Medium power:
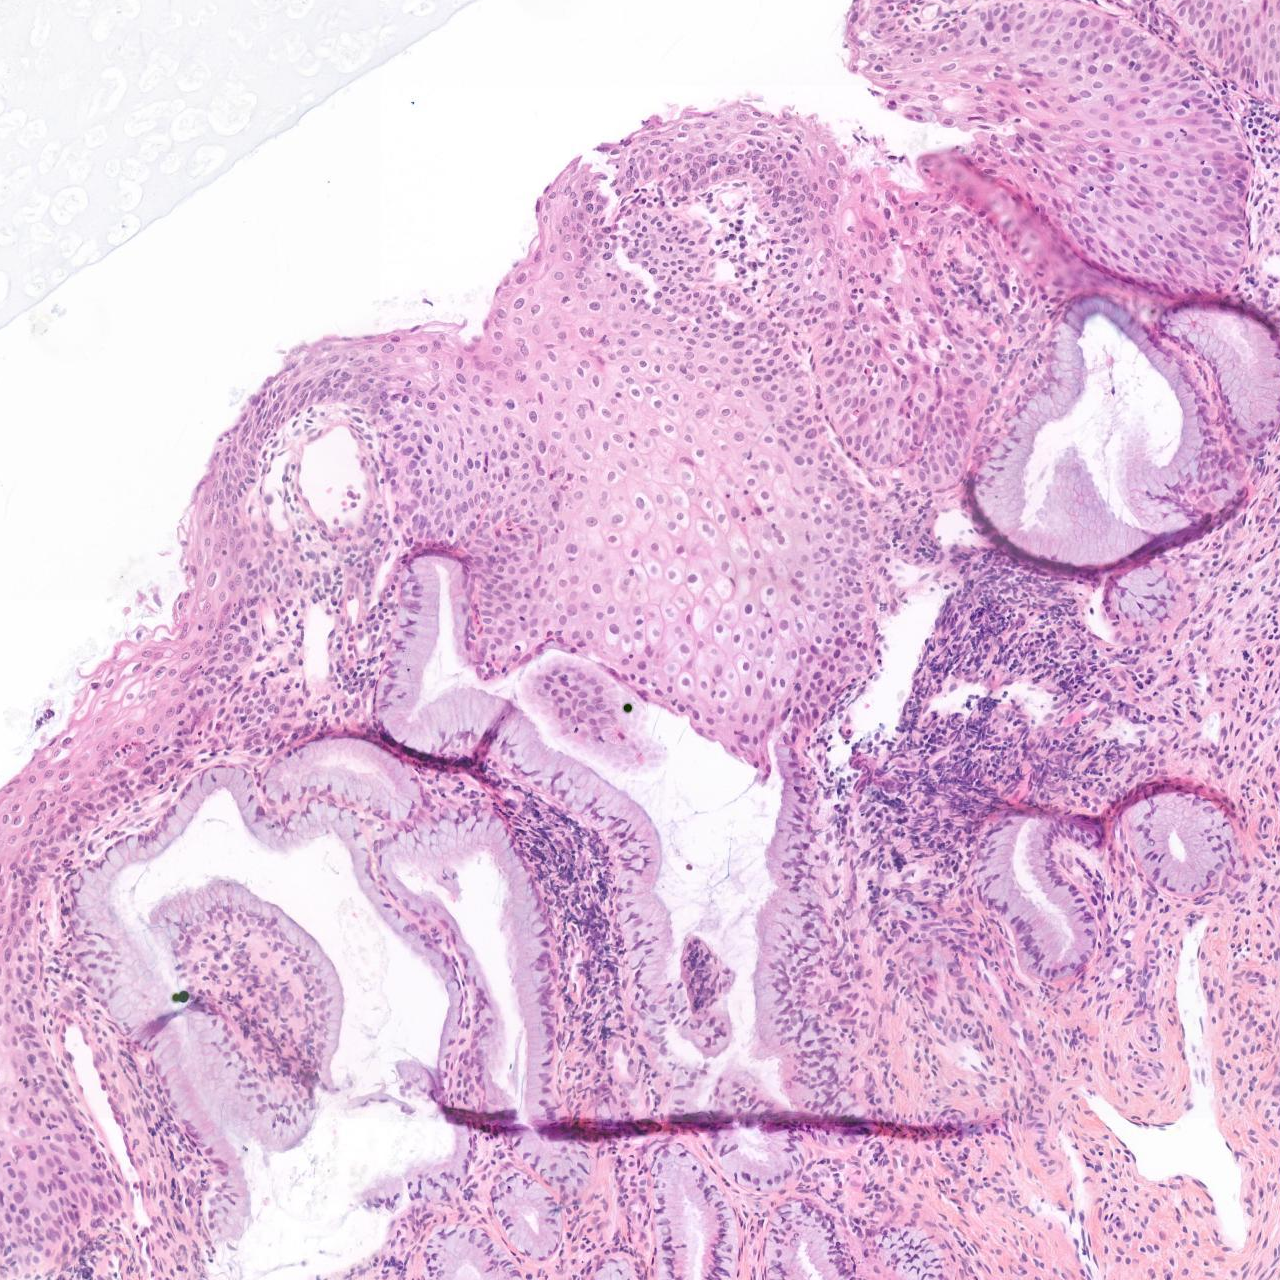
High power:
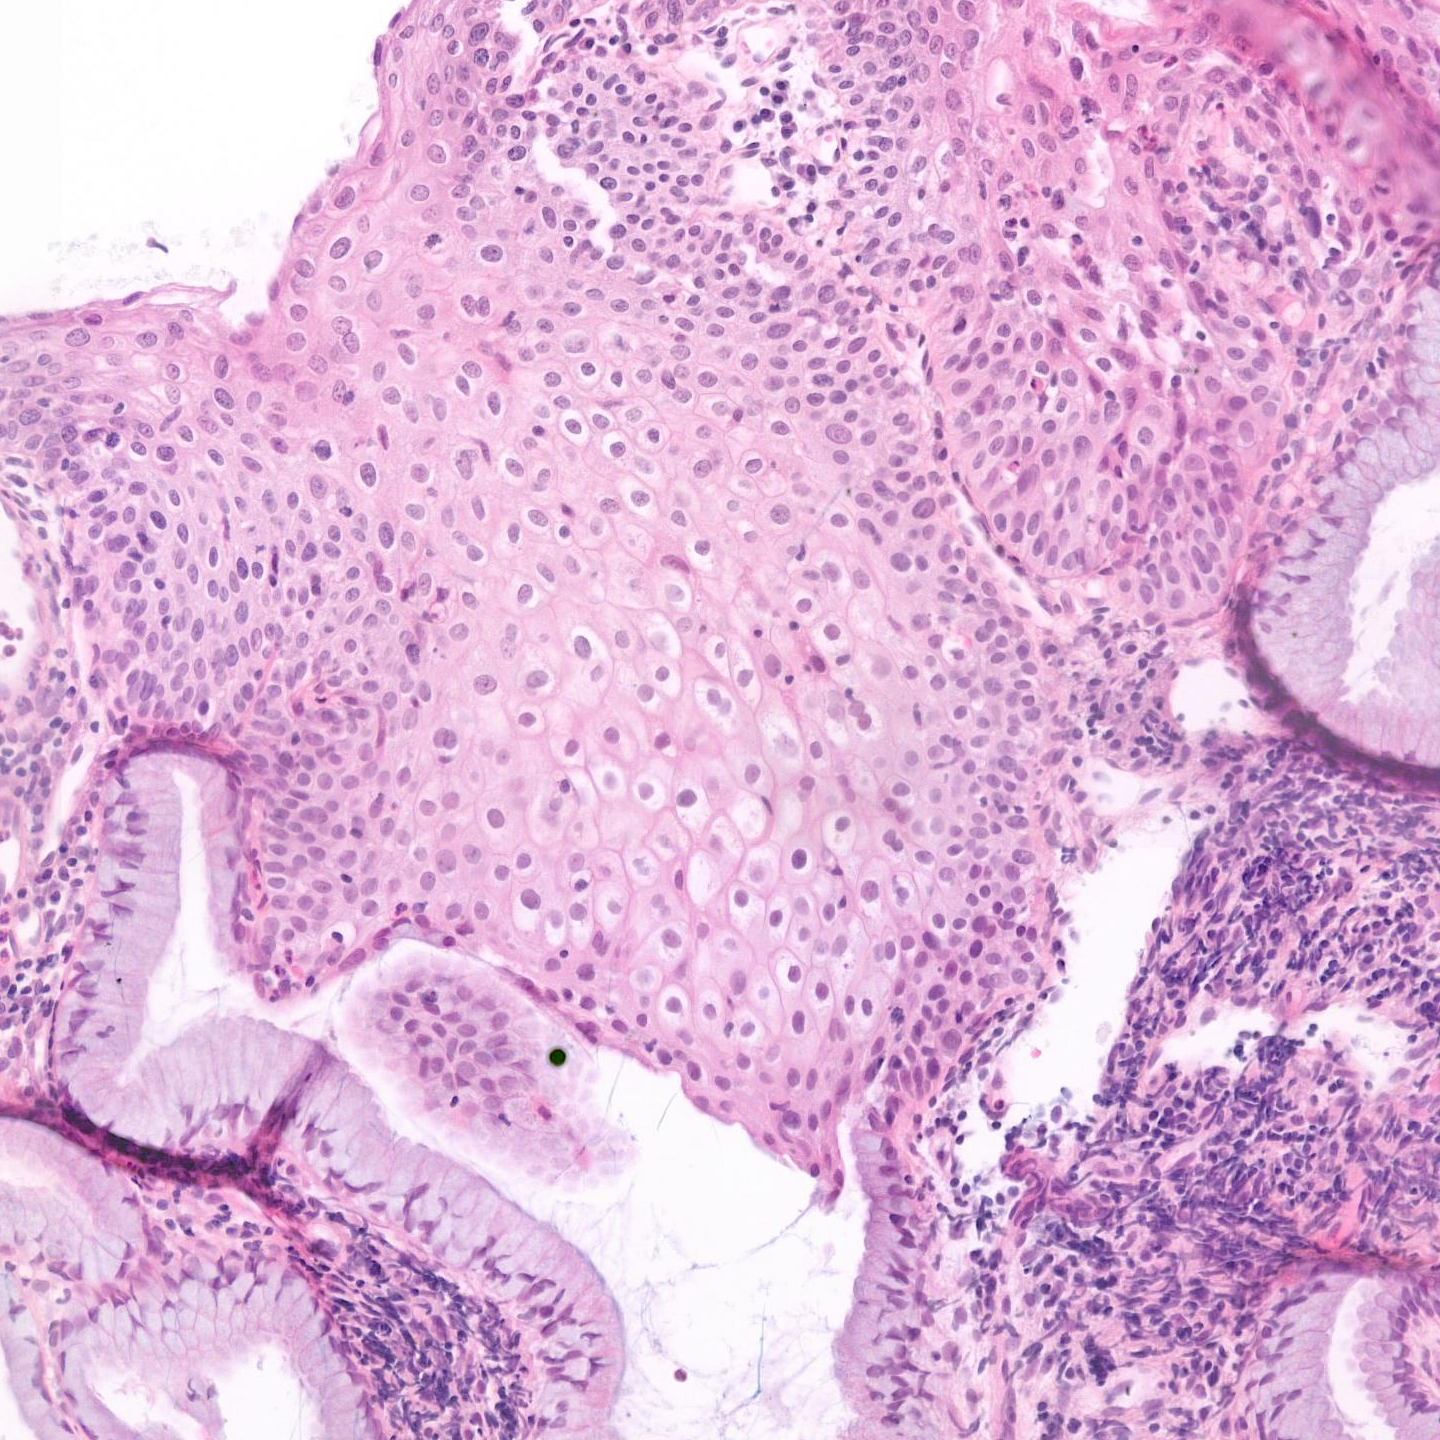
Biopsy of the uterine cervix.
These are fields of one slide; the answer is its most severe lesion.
LSIL (low-grade squamous intraepithelial lesion).